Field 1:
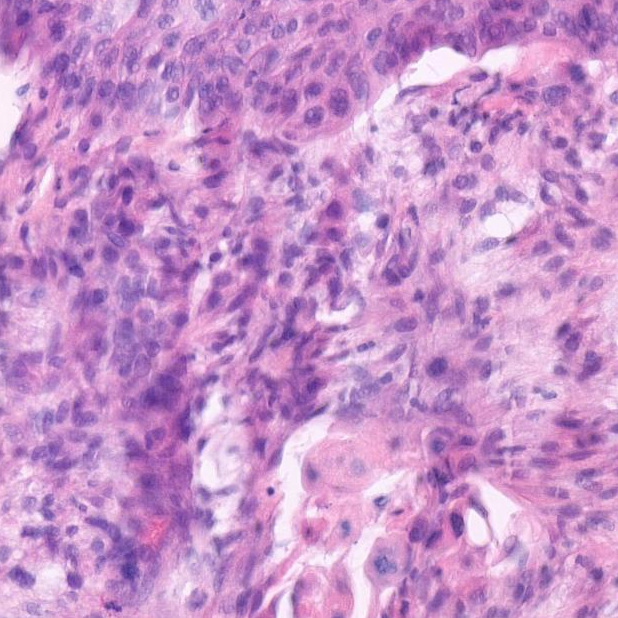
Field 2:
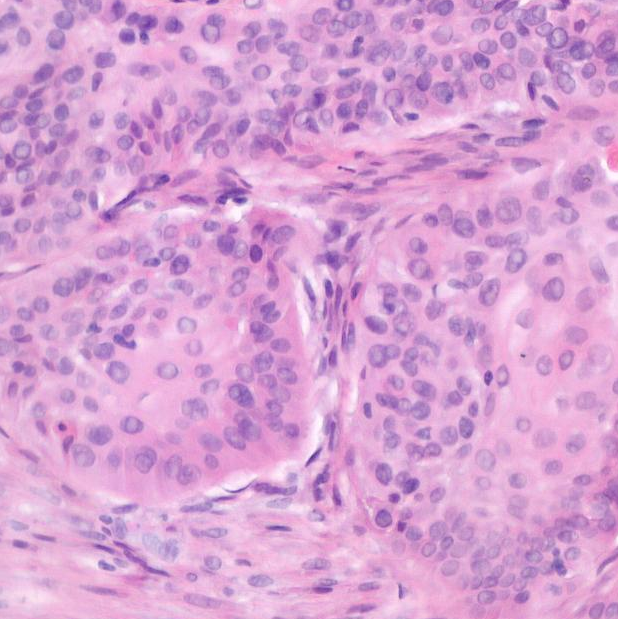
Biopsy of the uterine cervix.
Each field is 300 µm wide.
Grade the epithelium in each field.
Field 1: invasive squamous carcinoma.
Field 2: invasive squamous carcinoma.